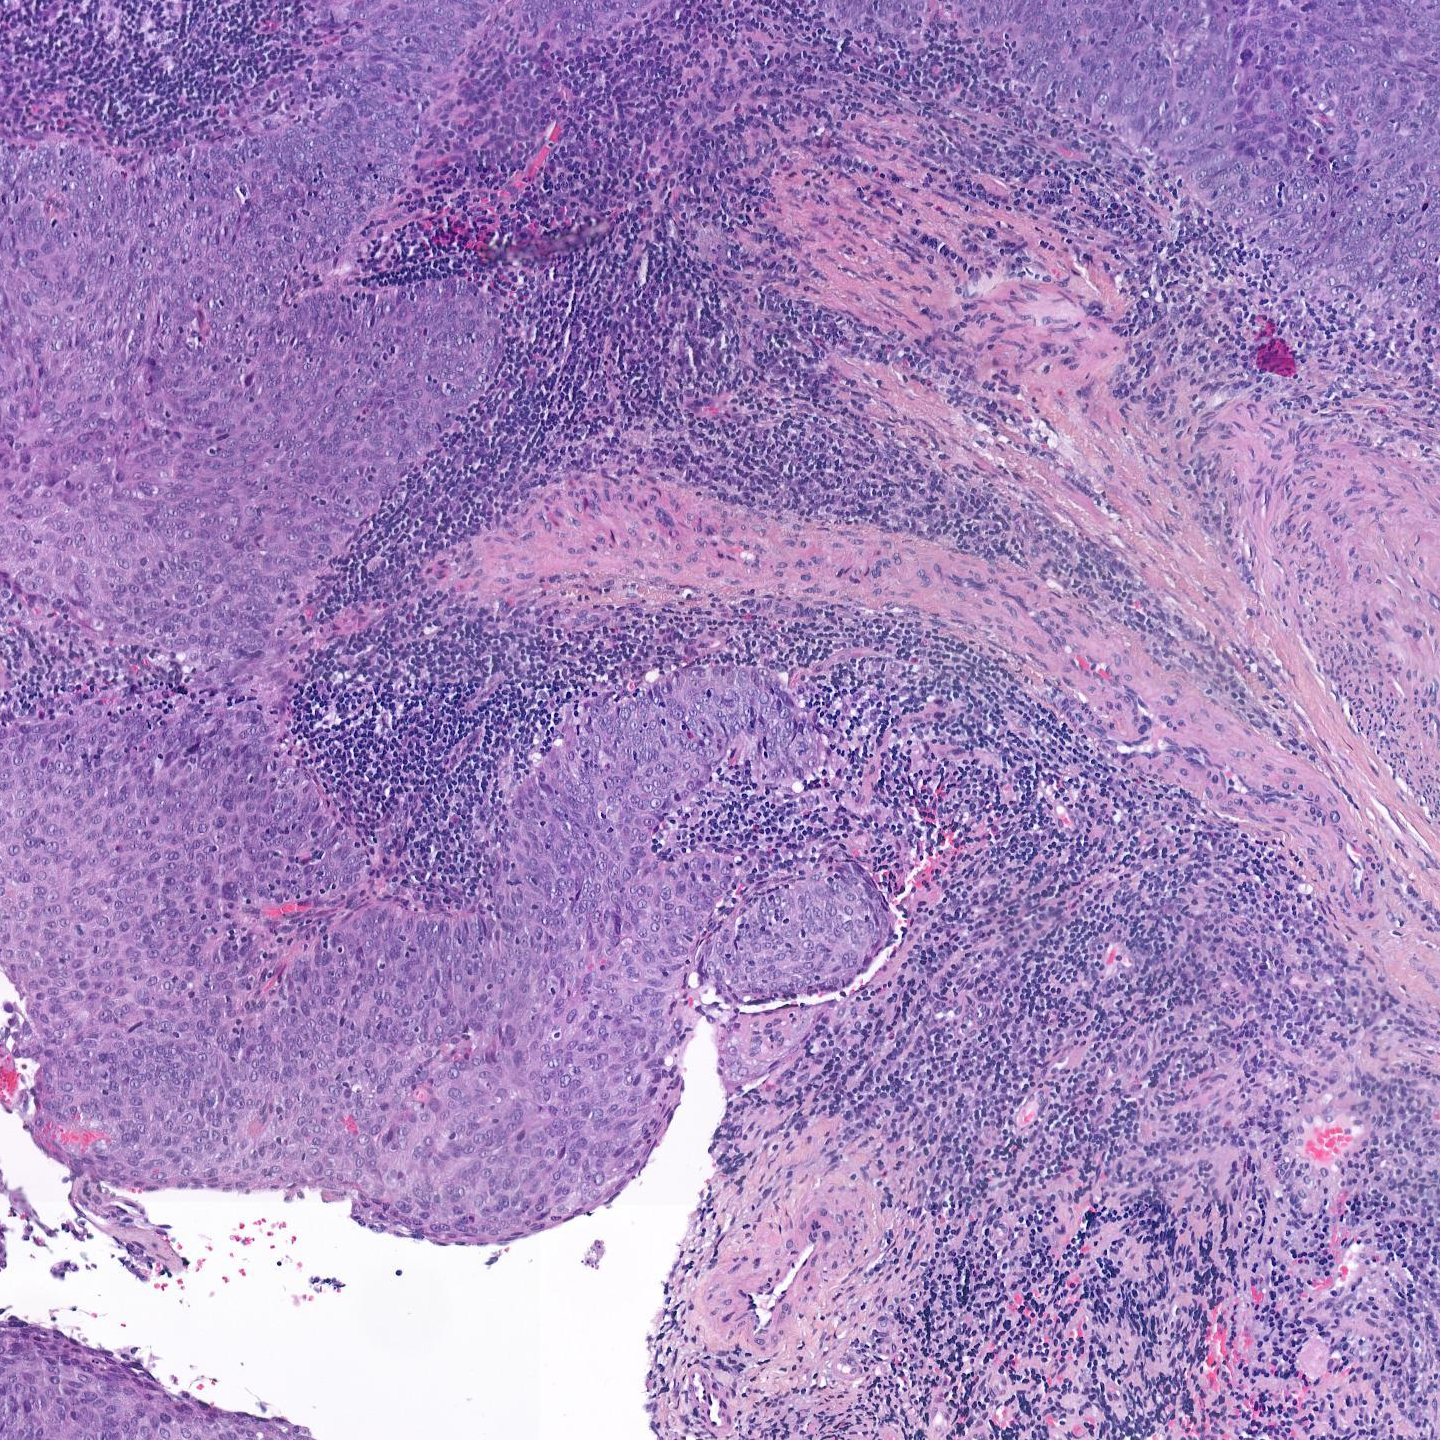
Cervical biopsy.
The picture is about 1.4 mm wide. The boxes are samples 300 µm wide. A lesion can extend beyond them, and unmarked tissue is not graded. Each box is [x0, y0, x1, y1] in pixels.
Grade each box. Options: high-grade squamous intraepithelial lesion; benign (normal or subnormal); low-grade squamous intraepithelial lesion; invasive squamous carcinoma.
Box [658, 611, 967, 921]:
Invasive squamous carcinoma.